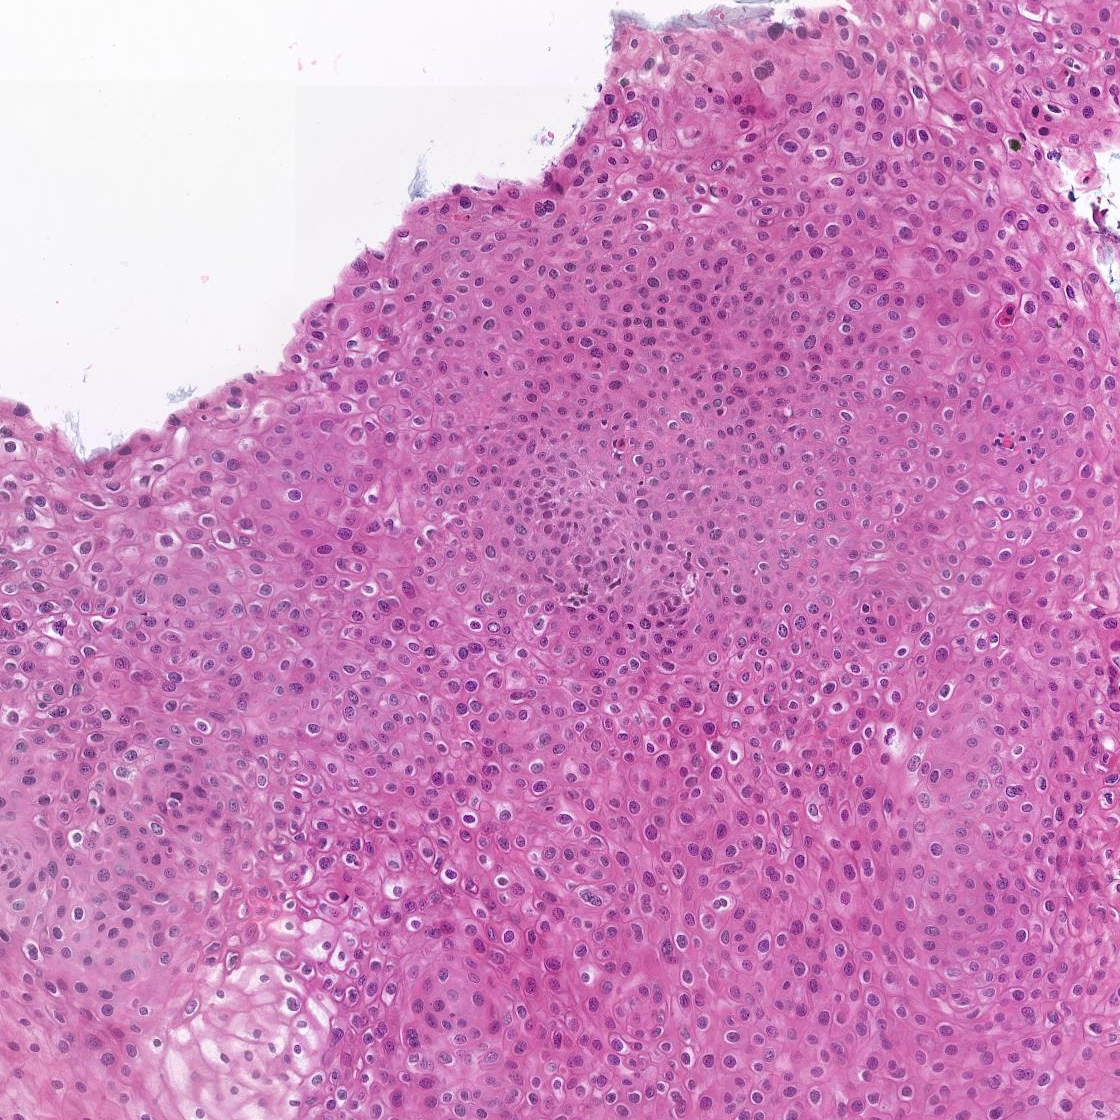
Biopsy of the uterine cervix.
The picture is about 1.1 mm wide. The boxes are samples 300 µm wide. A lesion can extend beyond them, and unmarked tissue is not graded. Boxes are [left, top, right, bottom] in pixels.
Low-grade squamous intraepithelial lesion: [0, 567, 250, 876]; [758, 581, 1067, 890]; [354, 774, 663, 1084]